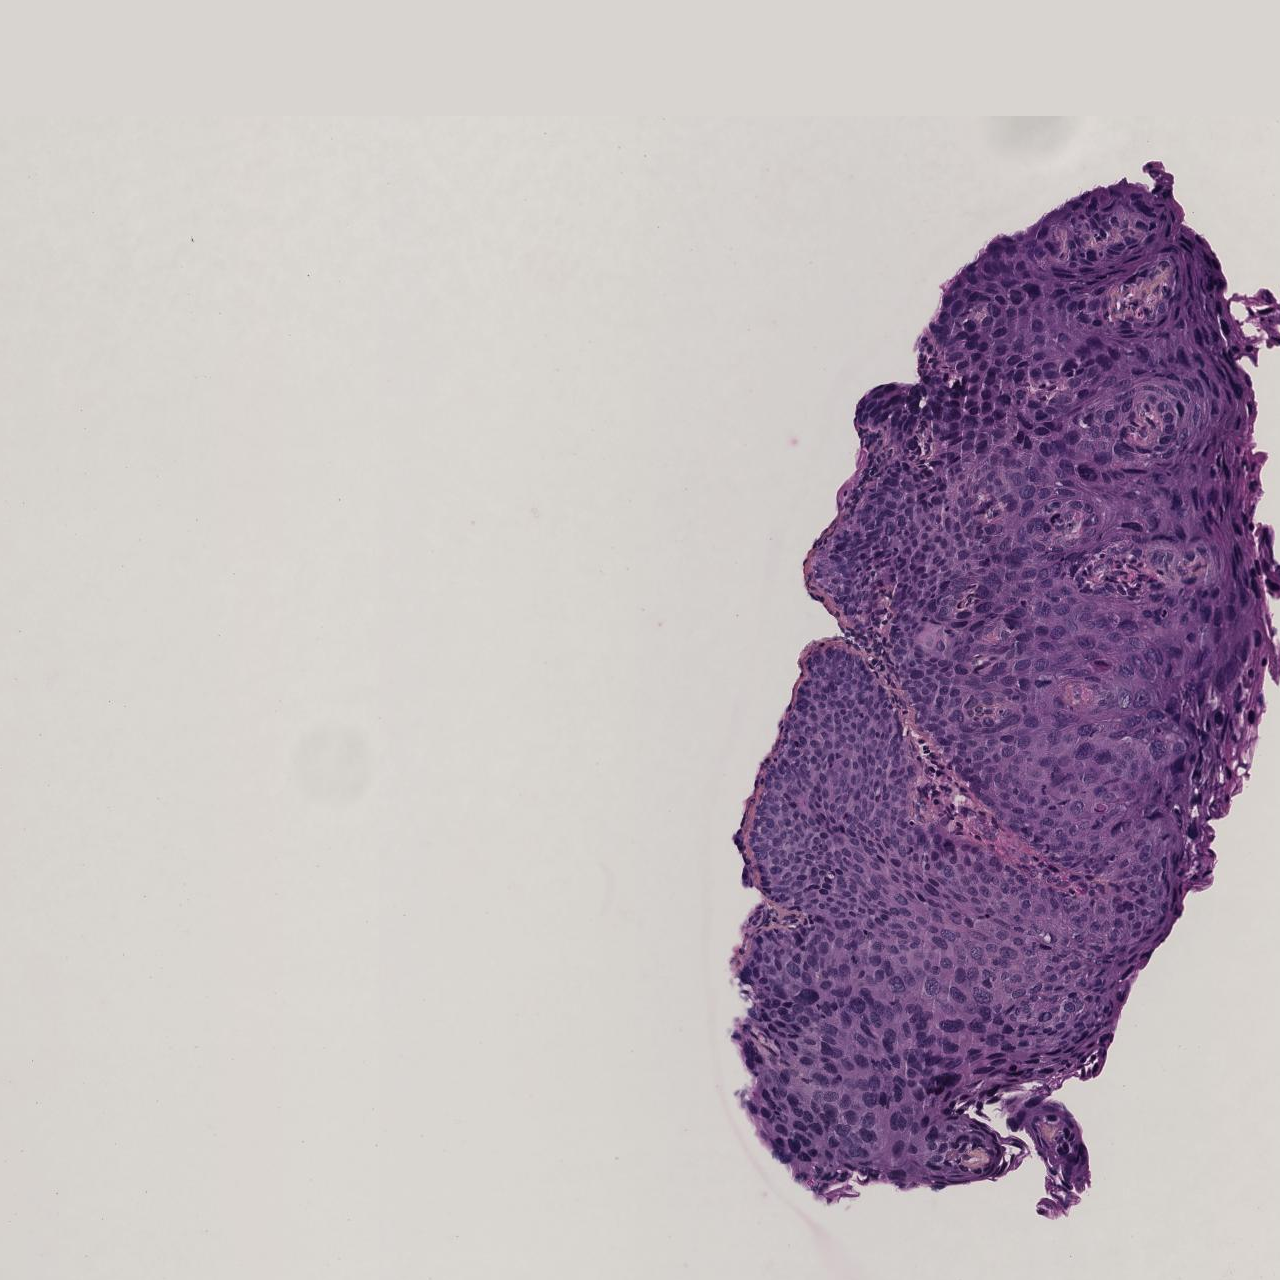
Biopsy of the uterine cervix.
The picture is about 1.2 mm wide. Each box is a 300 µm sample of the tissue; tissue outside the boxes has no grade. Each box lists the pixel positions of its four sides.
High-grade squamous intraepithelial lesion: left=692, top=483, right=1023, bottom=814; left=597, top=823, right=928, bottom=1154